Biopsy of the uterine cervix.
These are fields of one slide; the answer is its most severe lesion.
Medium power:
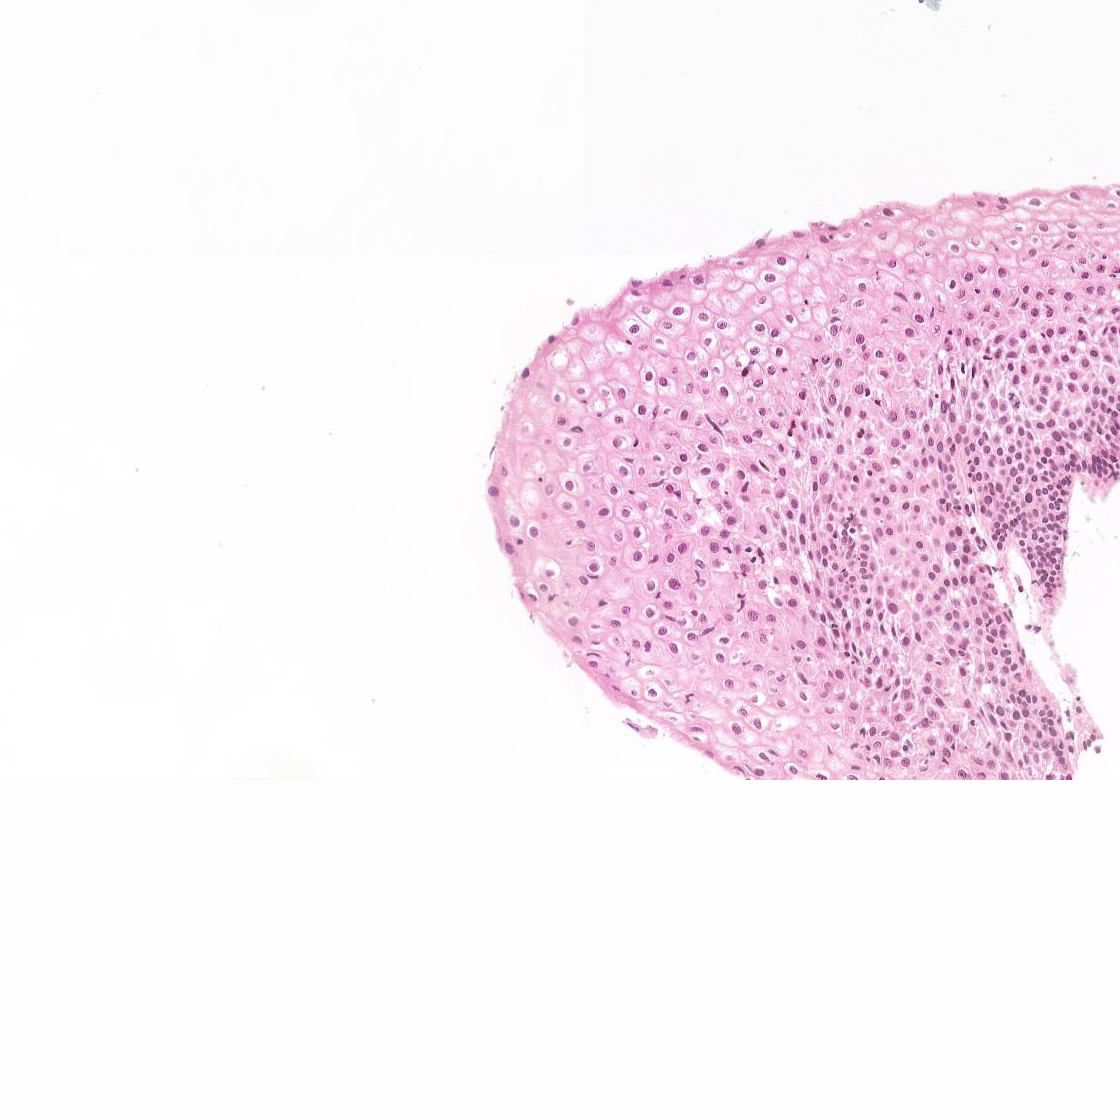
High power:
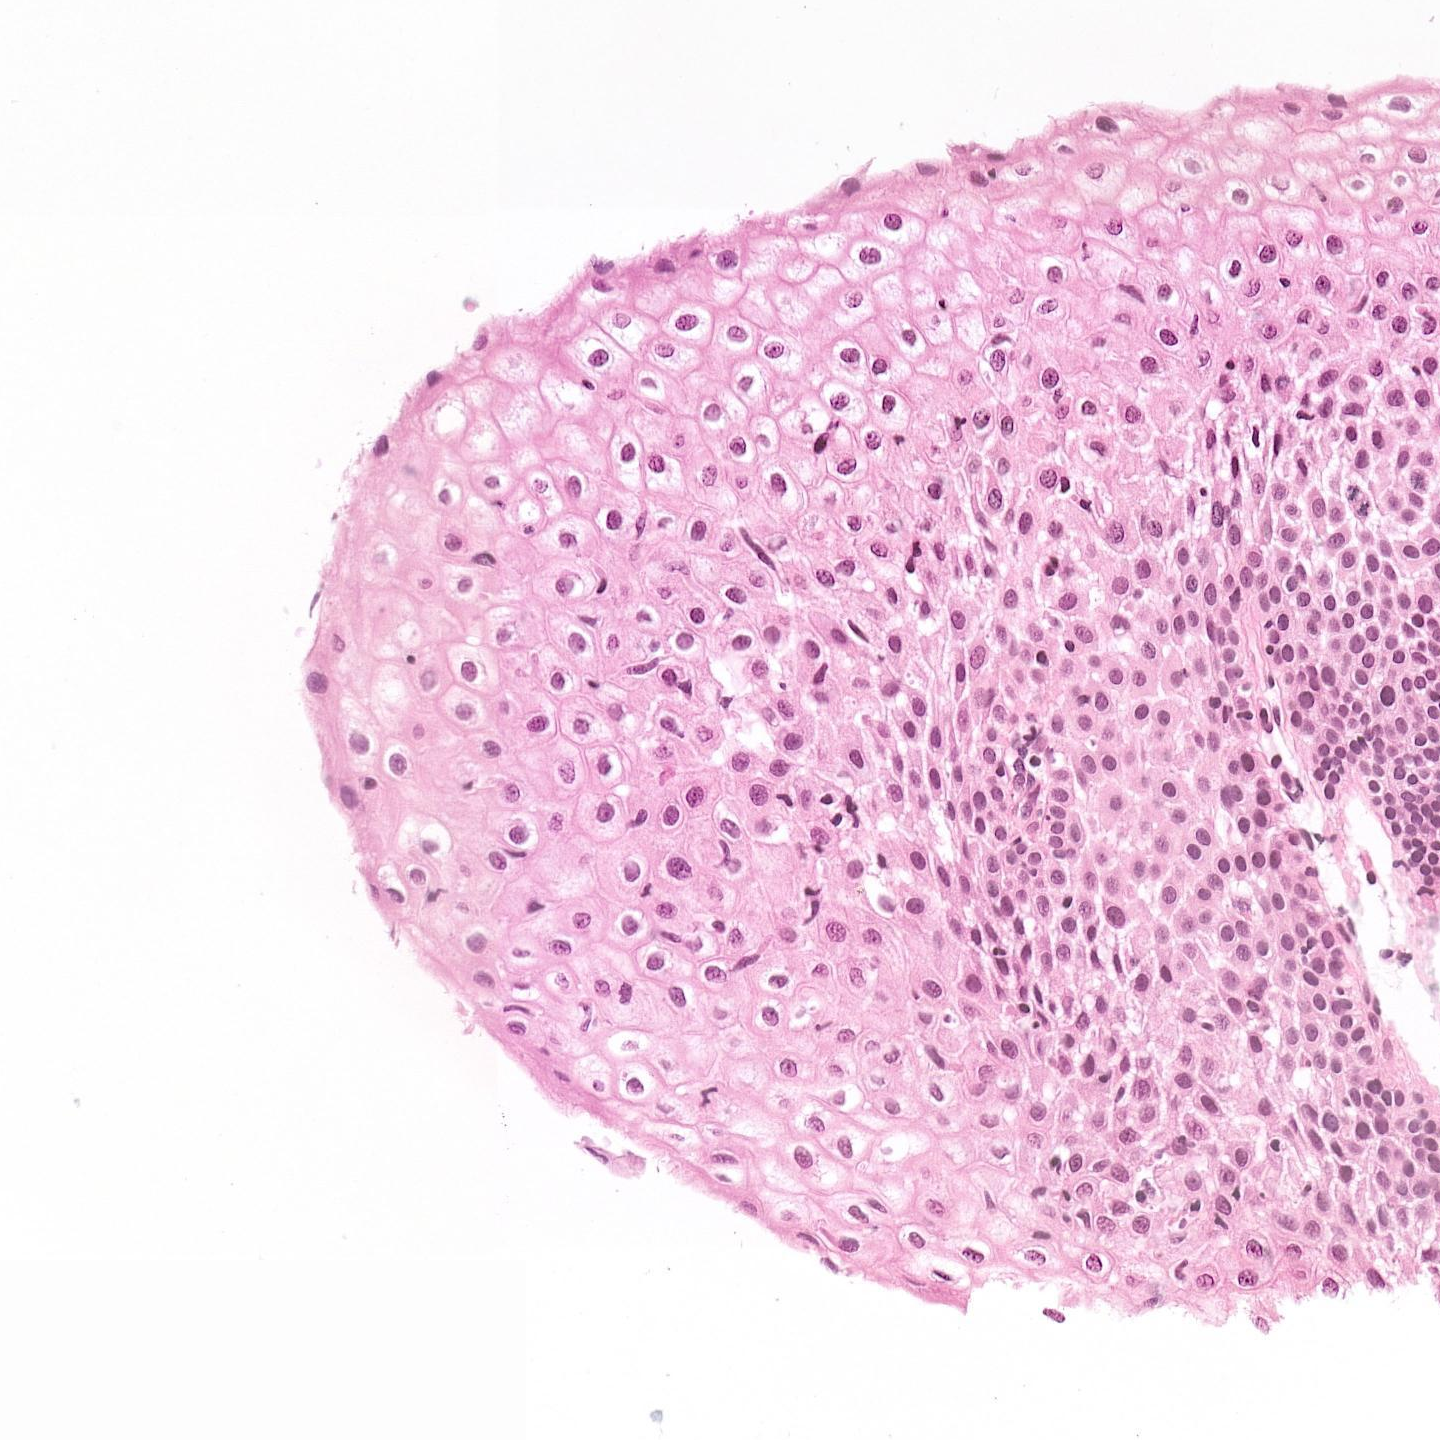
Most severe finding on the slide: LSIL (low-grade squamous intraepithelial lesion).